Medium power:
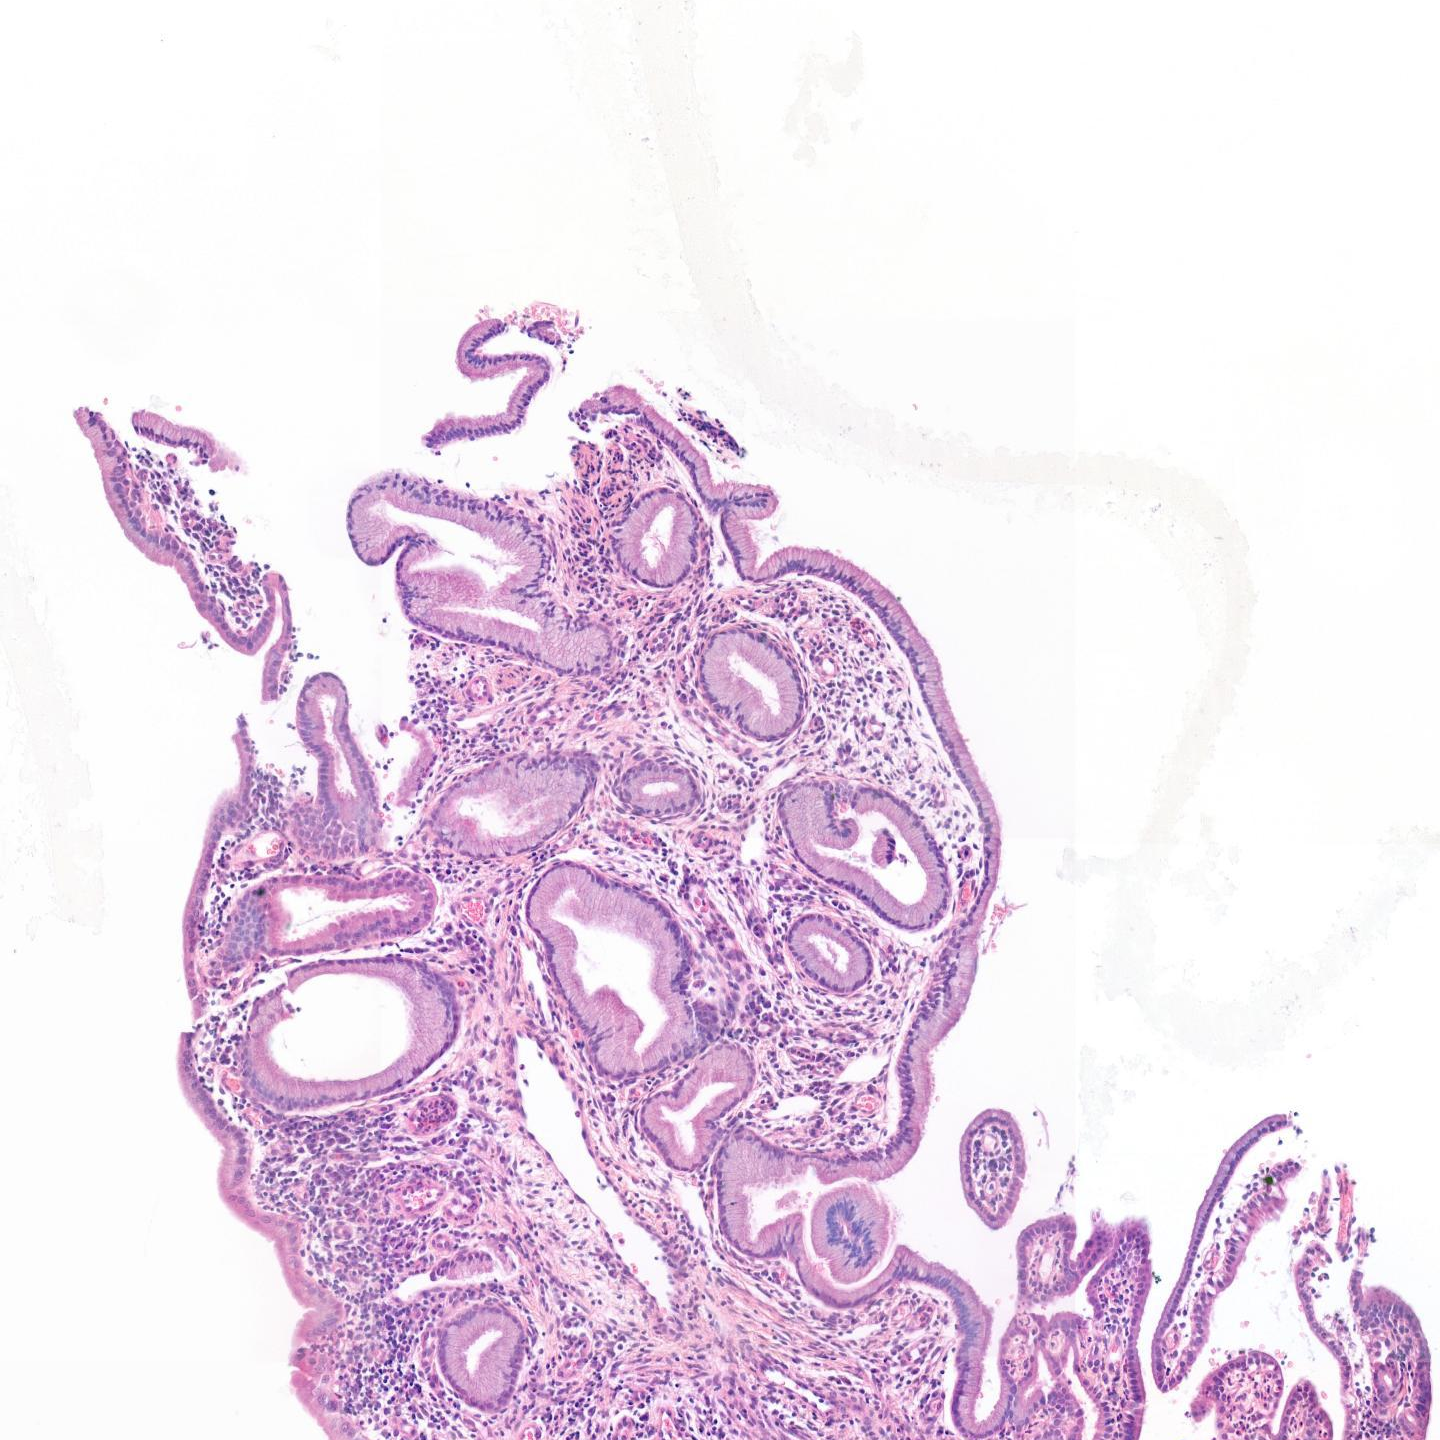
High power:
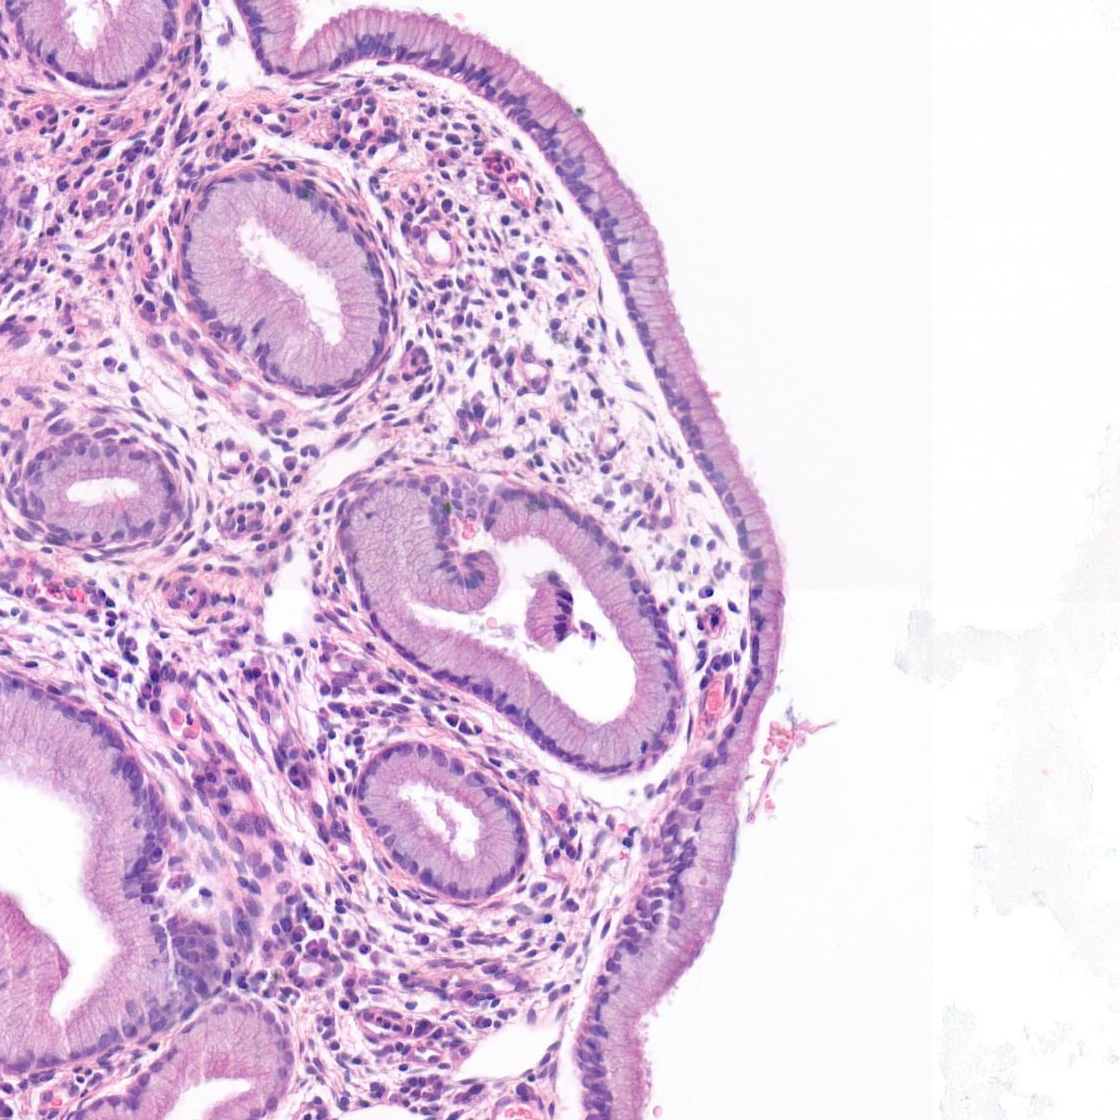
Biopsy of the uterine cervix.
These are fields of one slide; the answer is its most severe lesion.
Most severe finding on the slide: benign.